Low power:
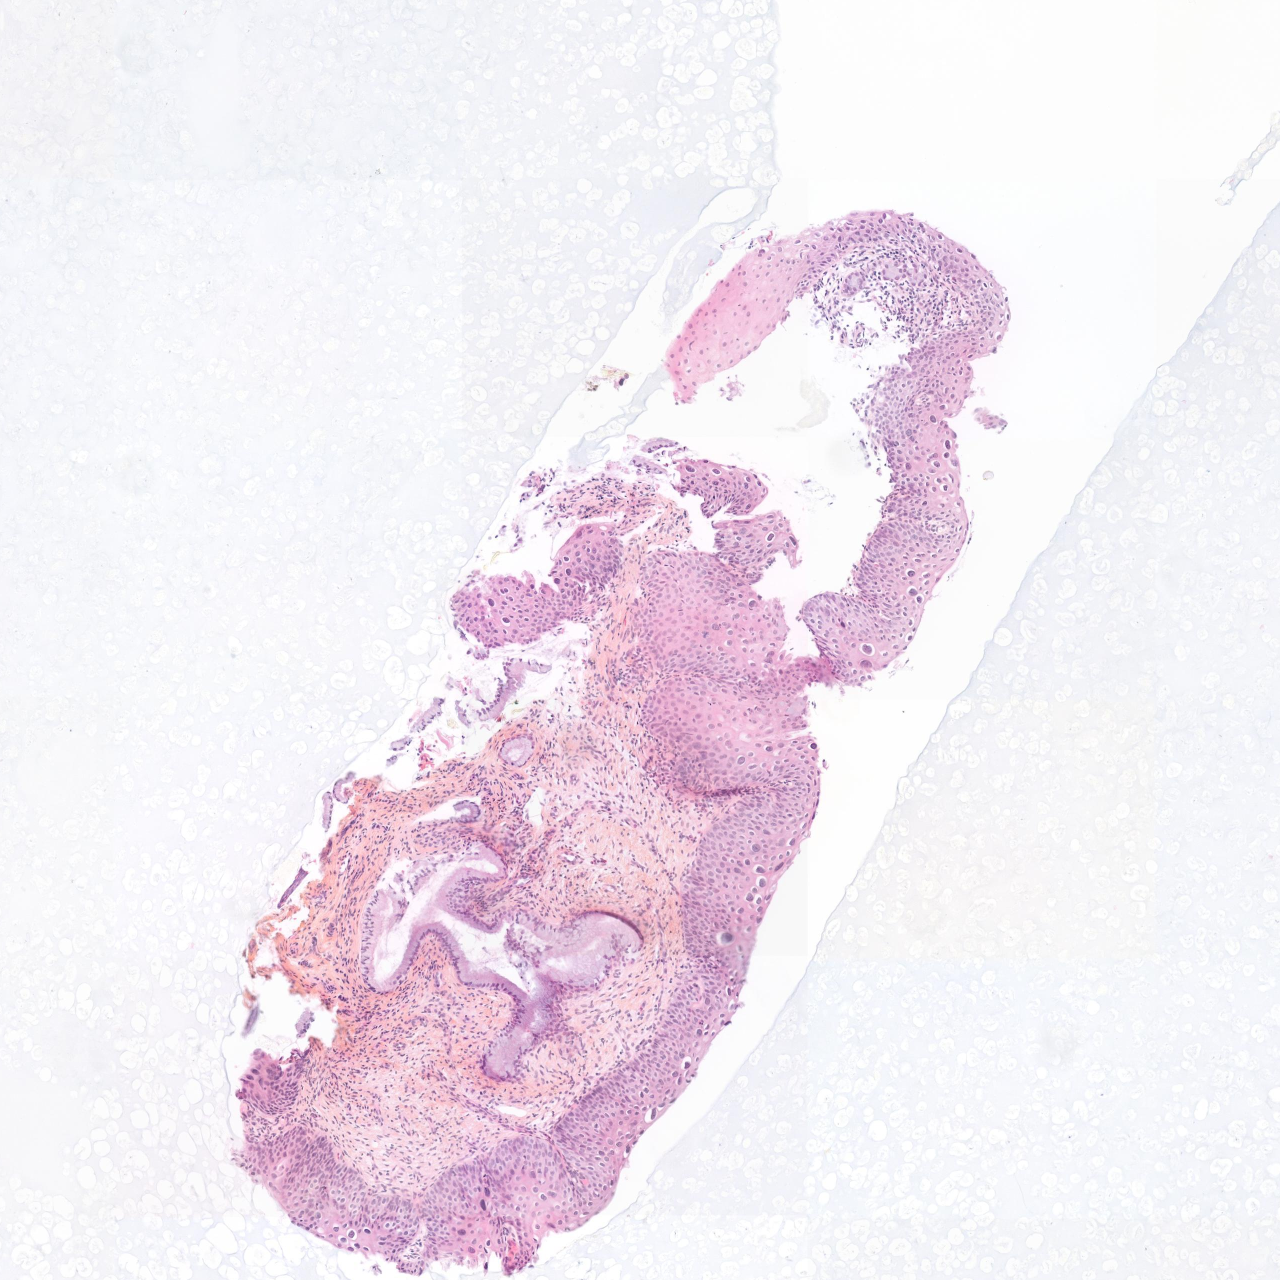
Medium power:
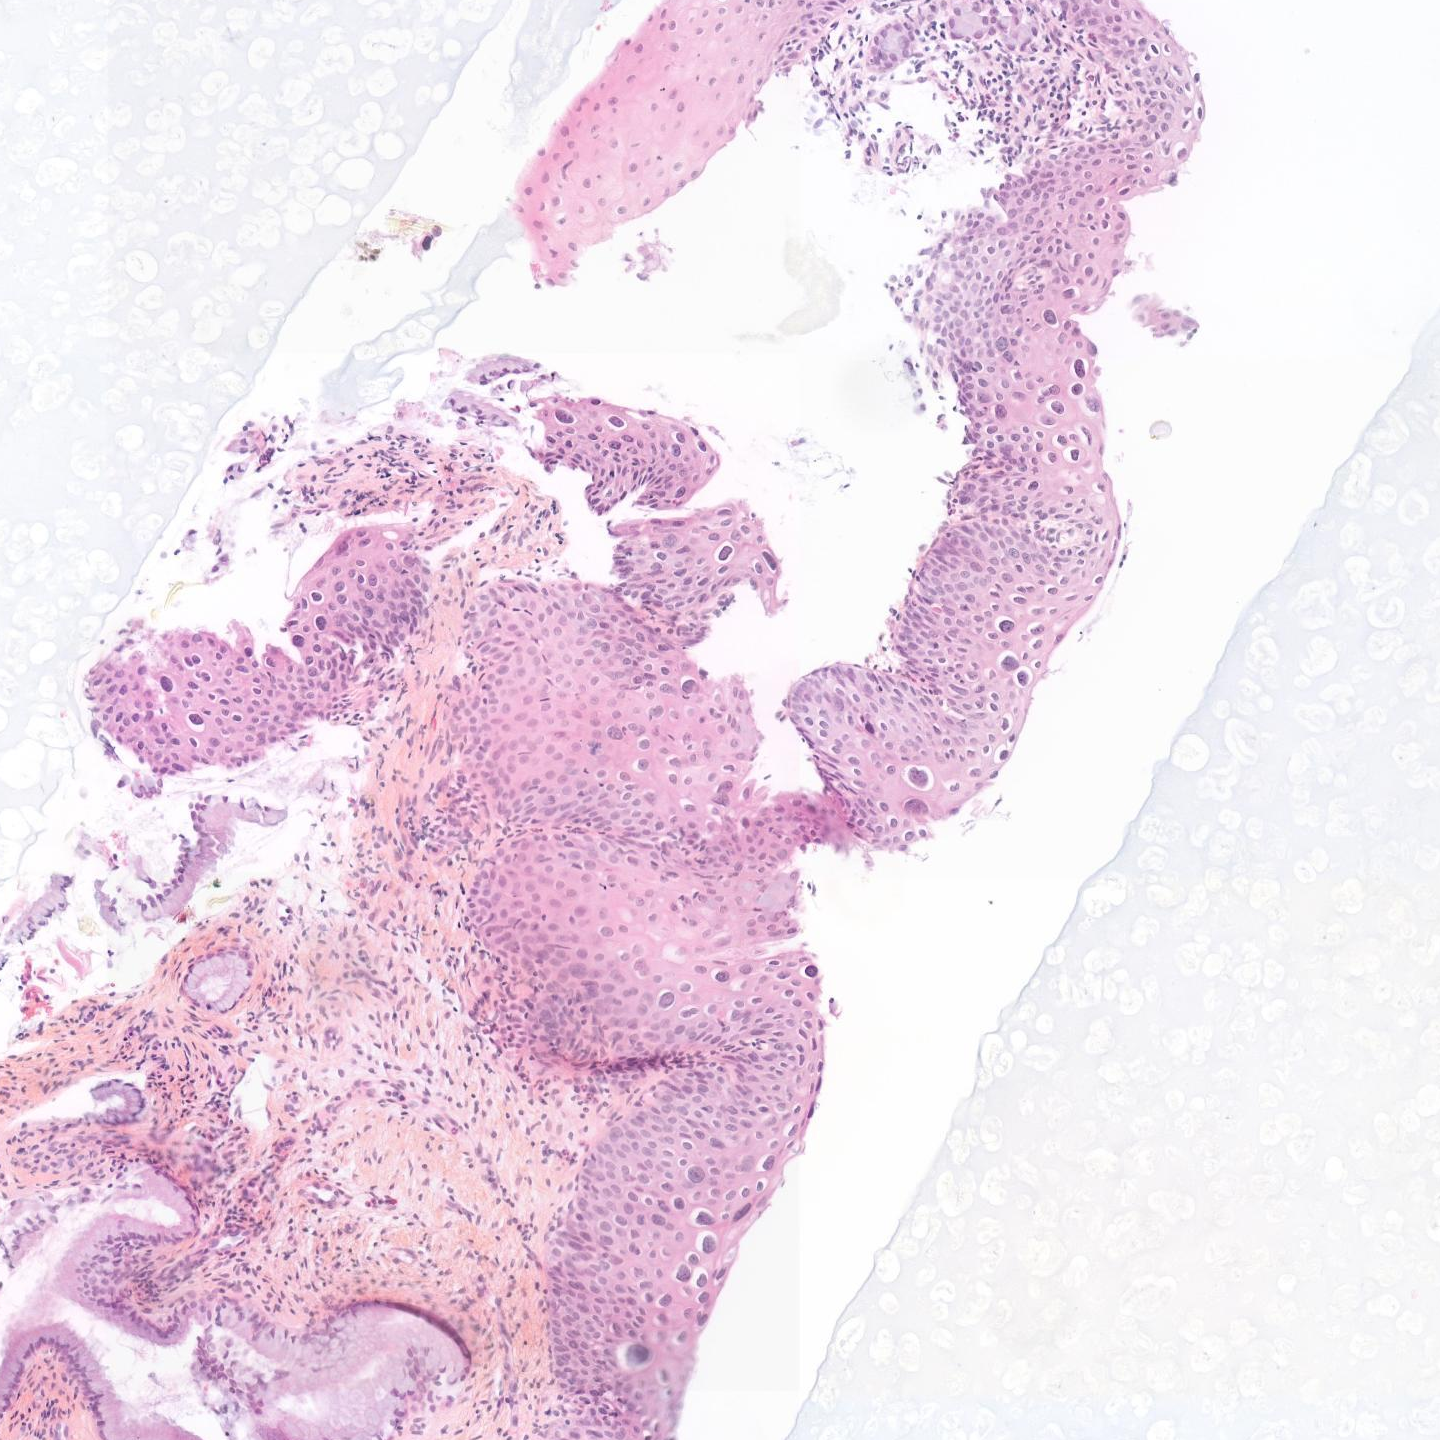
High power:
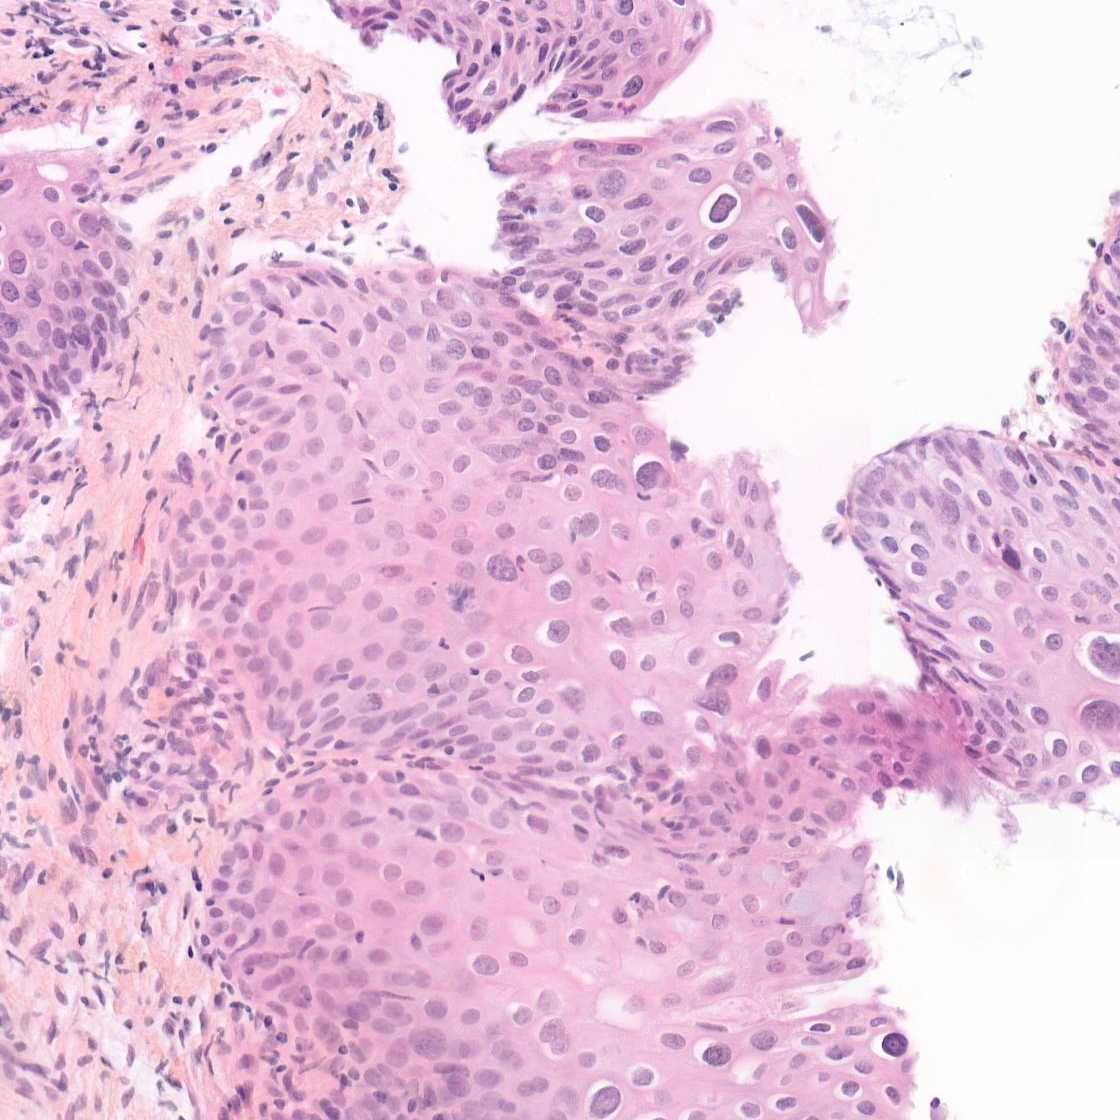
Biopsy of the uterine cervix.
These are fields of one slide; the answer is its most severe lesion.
Most severe finding on the slide: high-grade squamous intraepithelial lesion.